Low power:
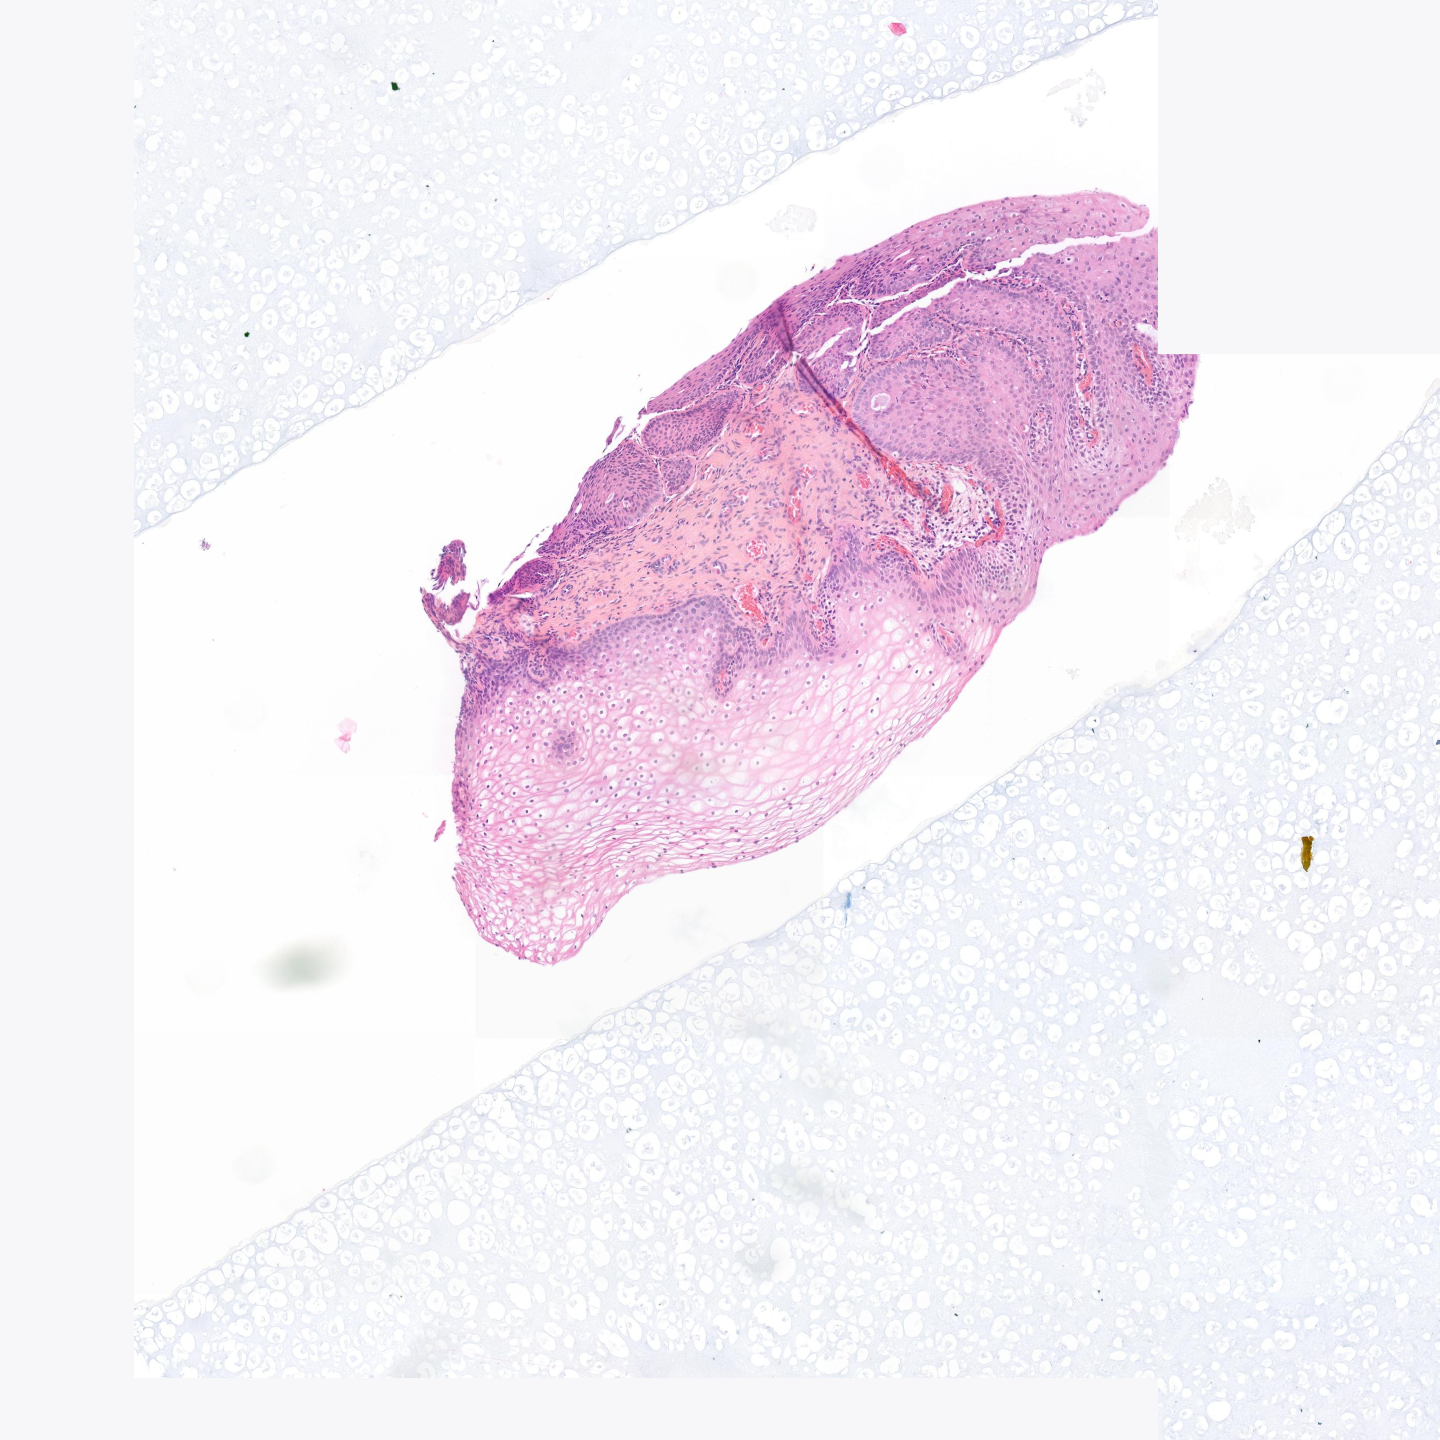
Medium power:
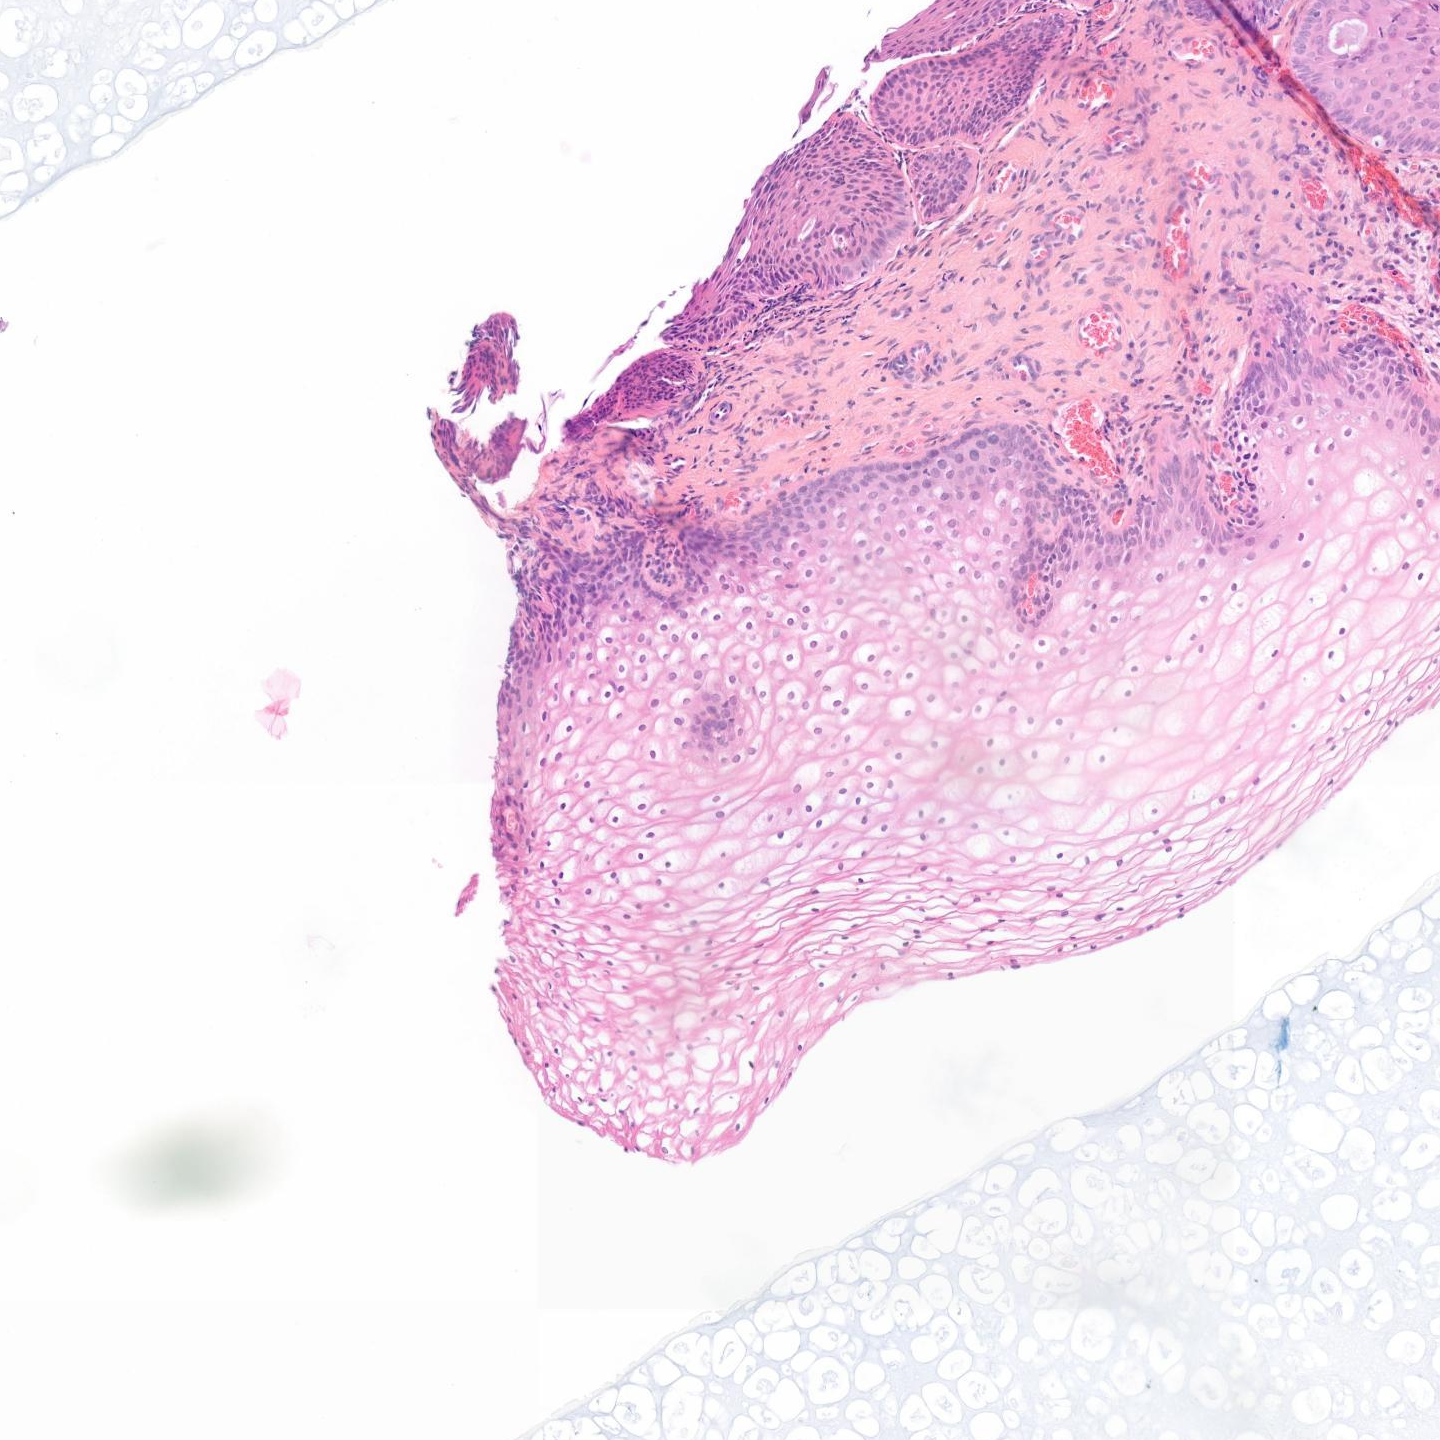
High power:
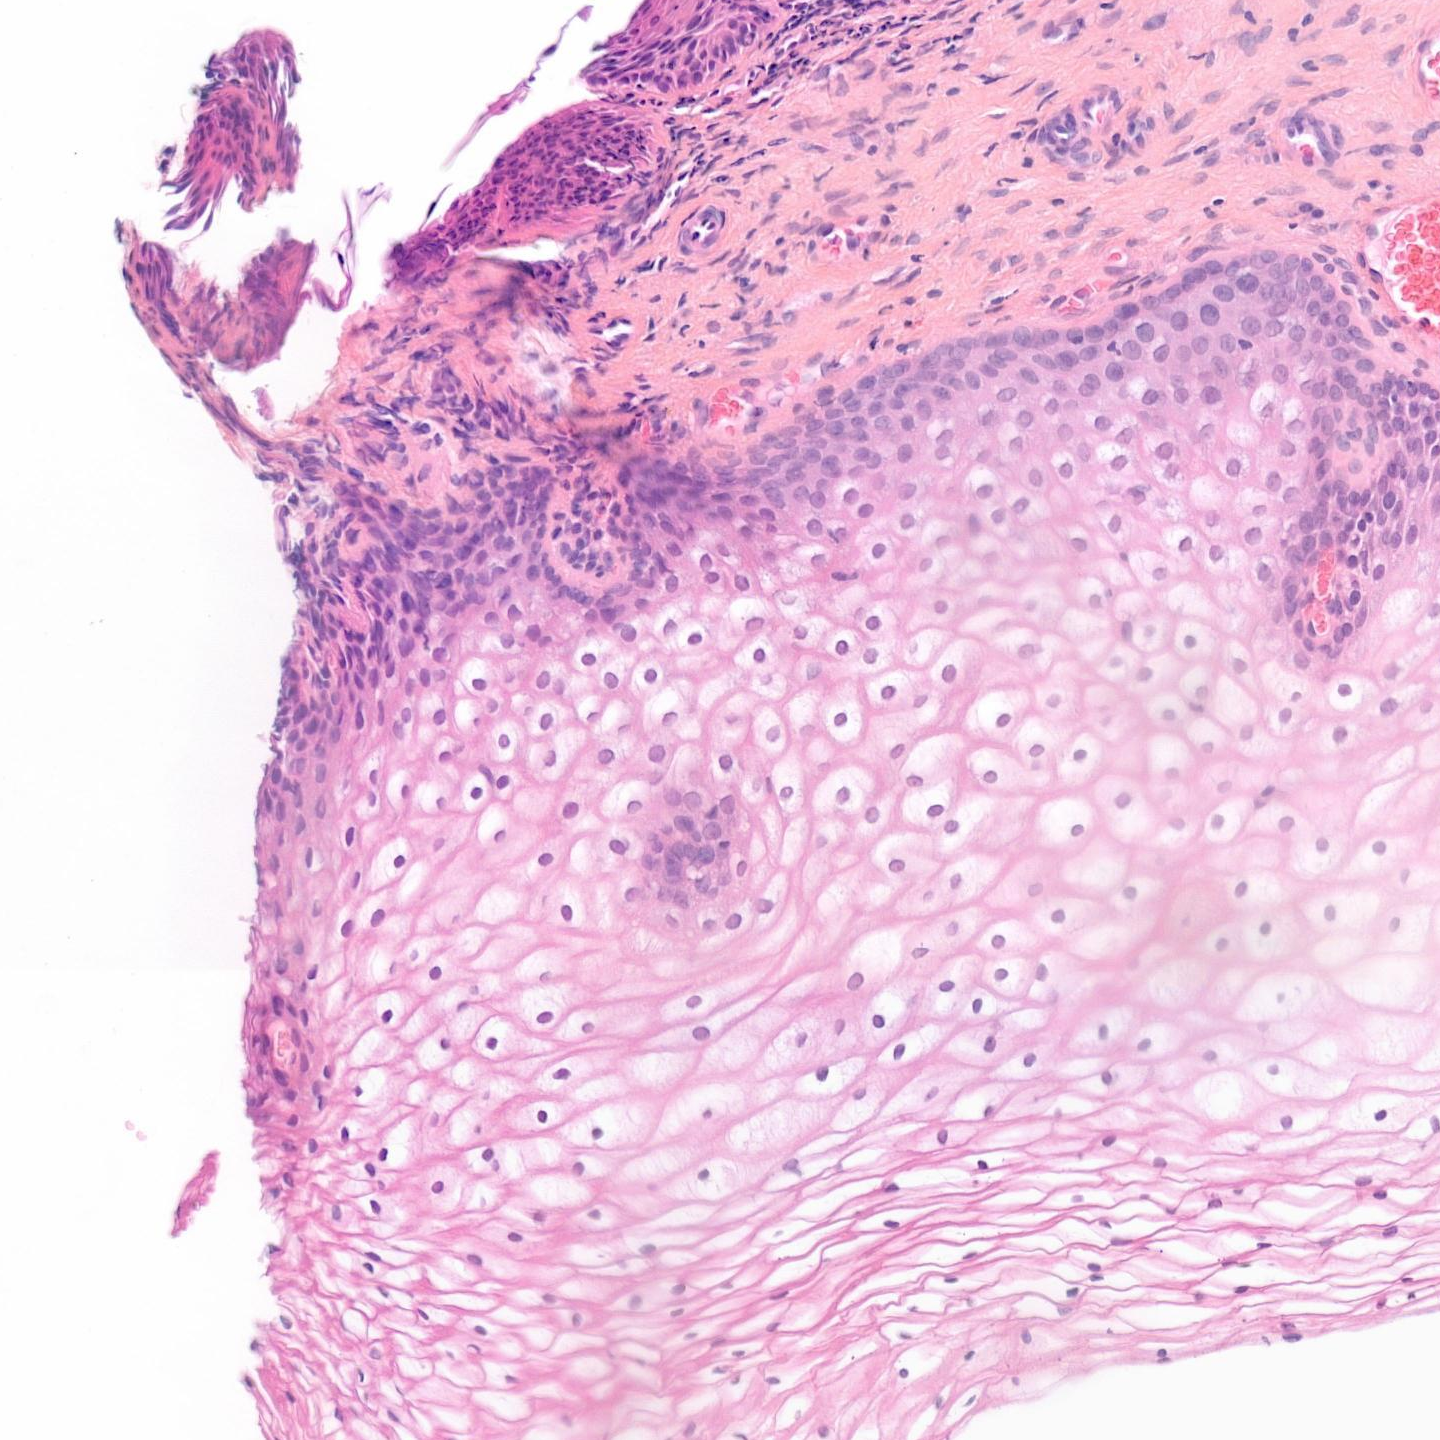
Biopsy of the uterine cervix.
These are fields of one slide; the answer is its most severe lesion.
Benign.